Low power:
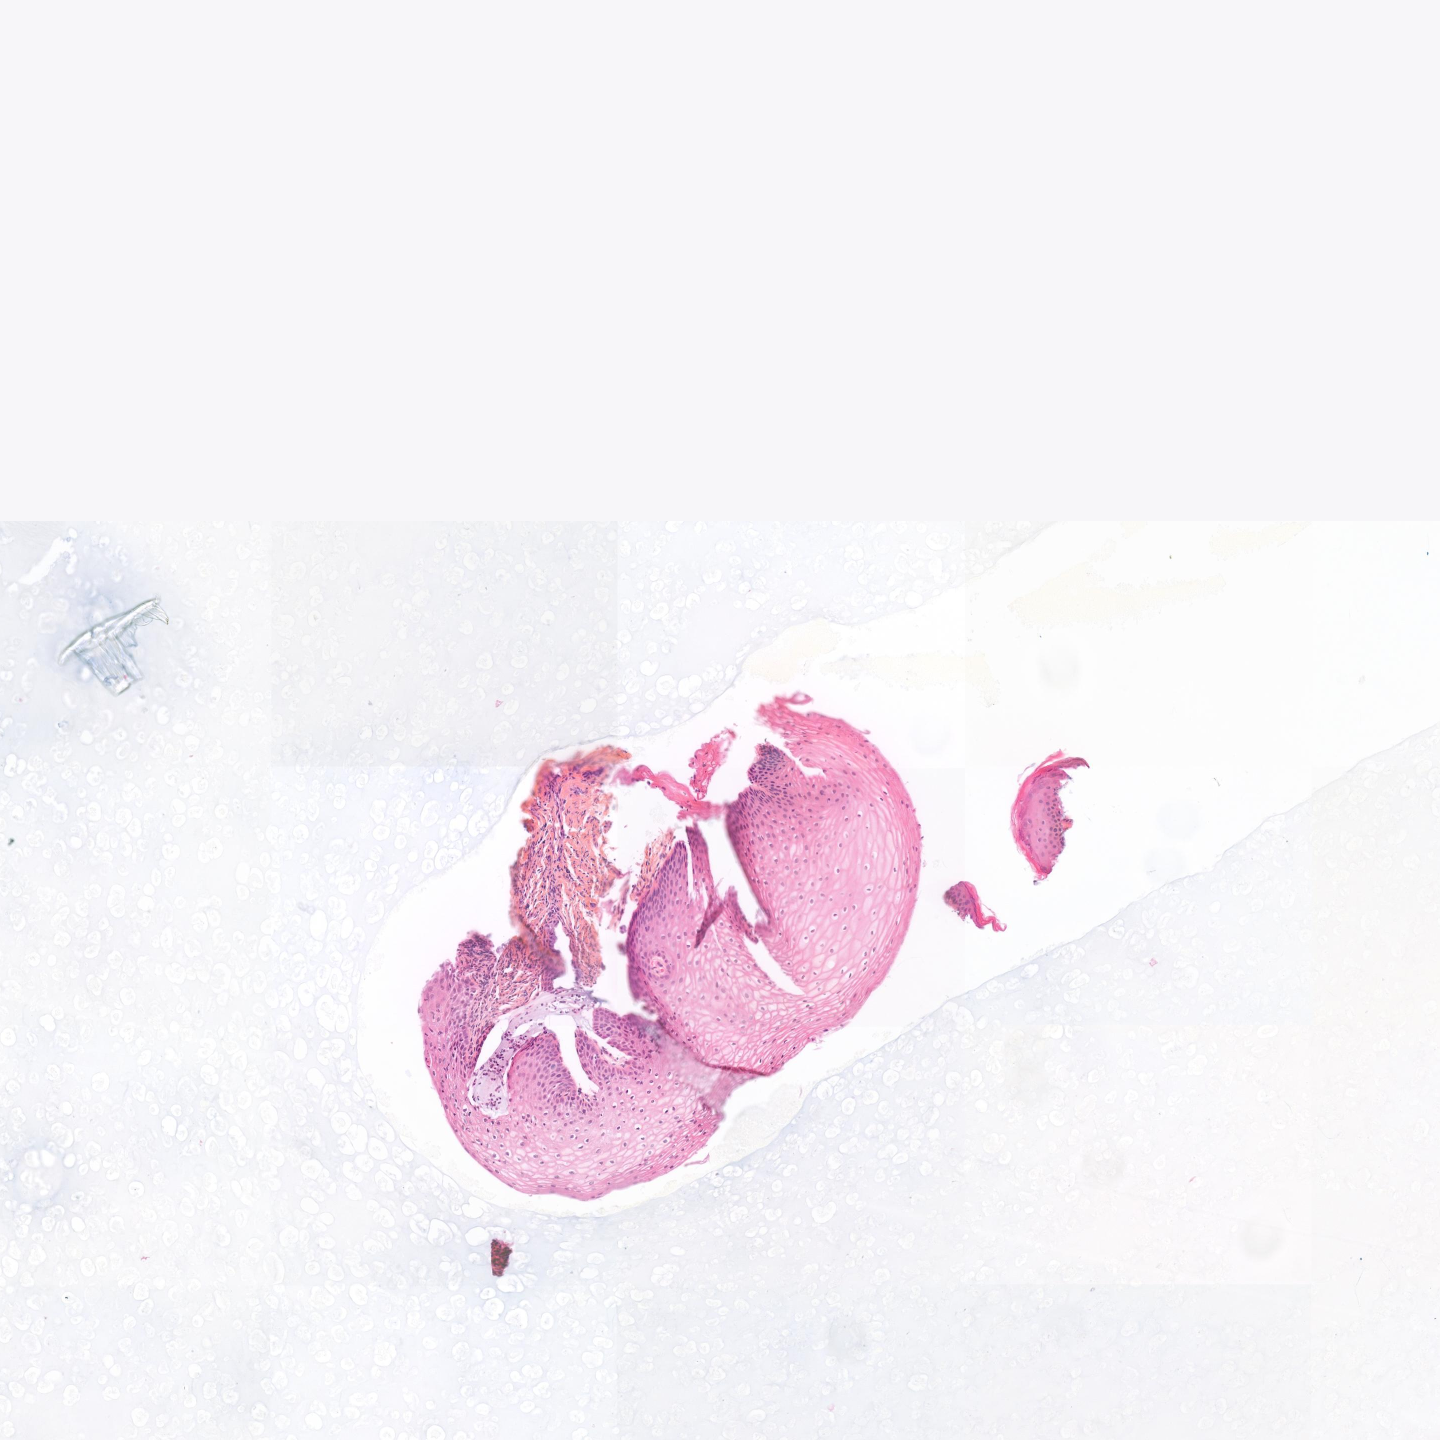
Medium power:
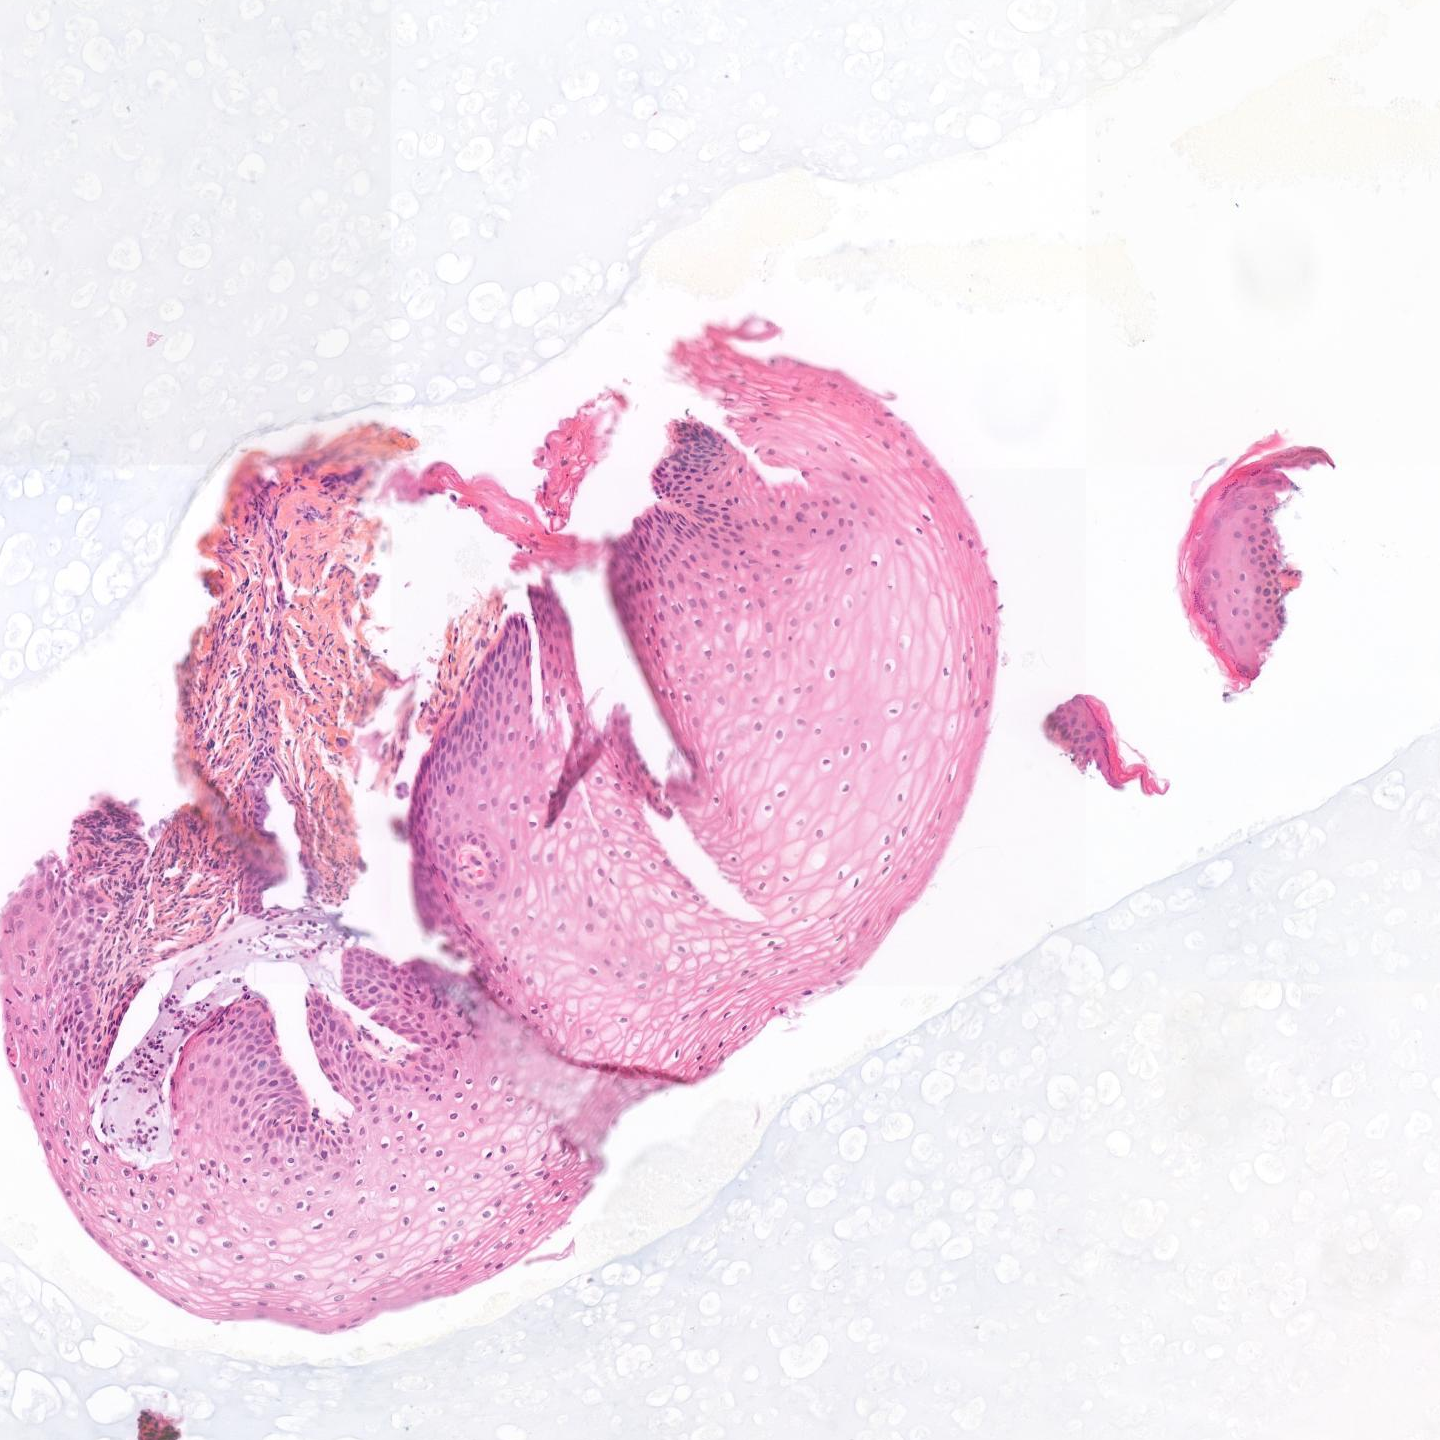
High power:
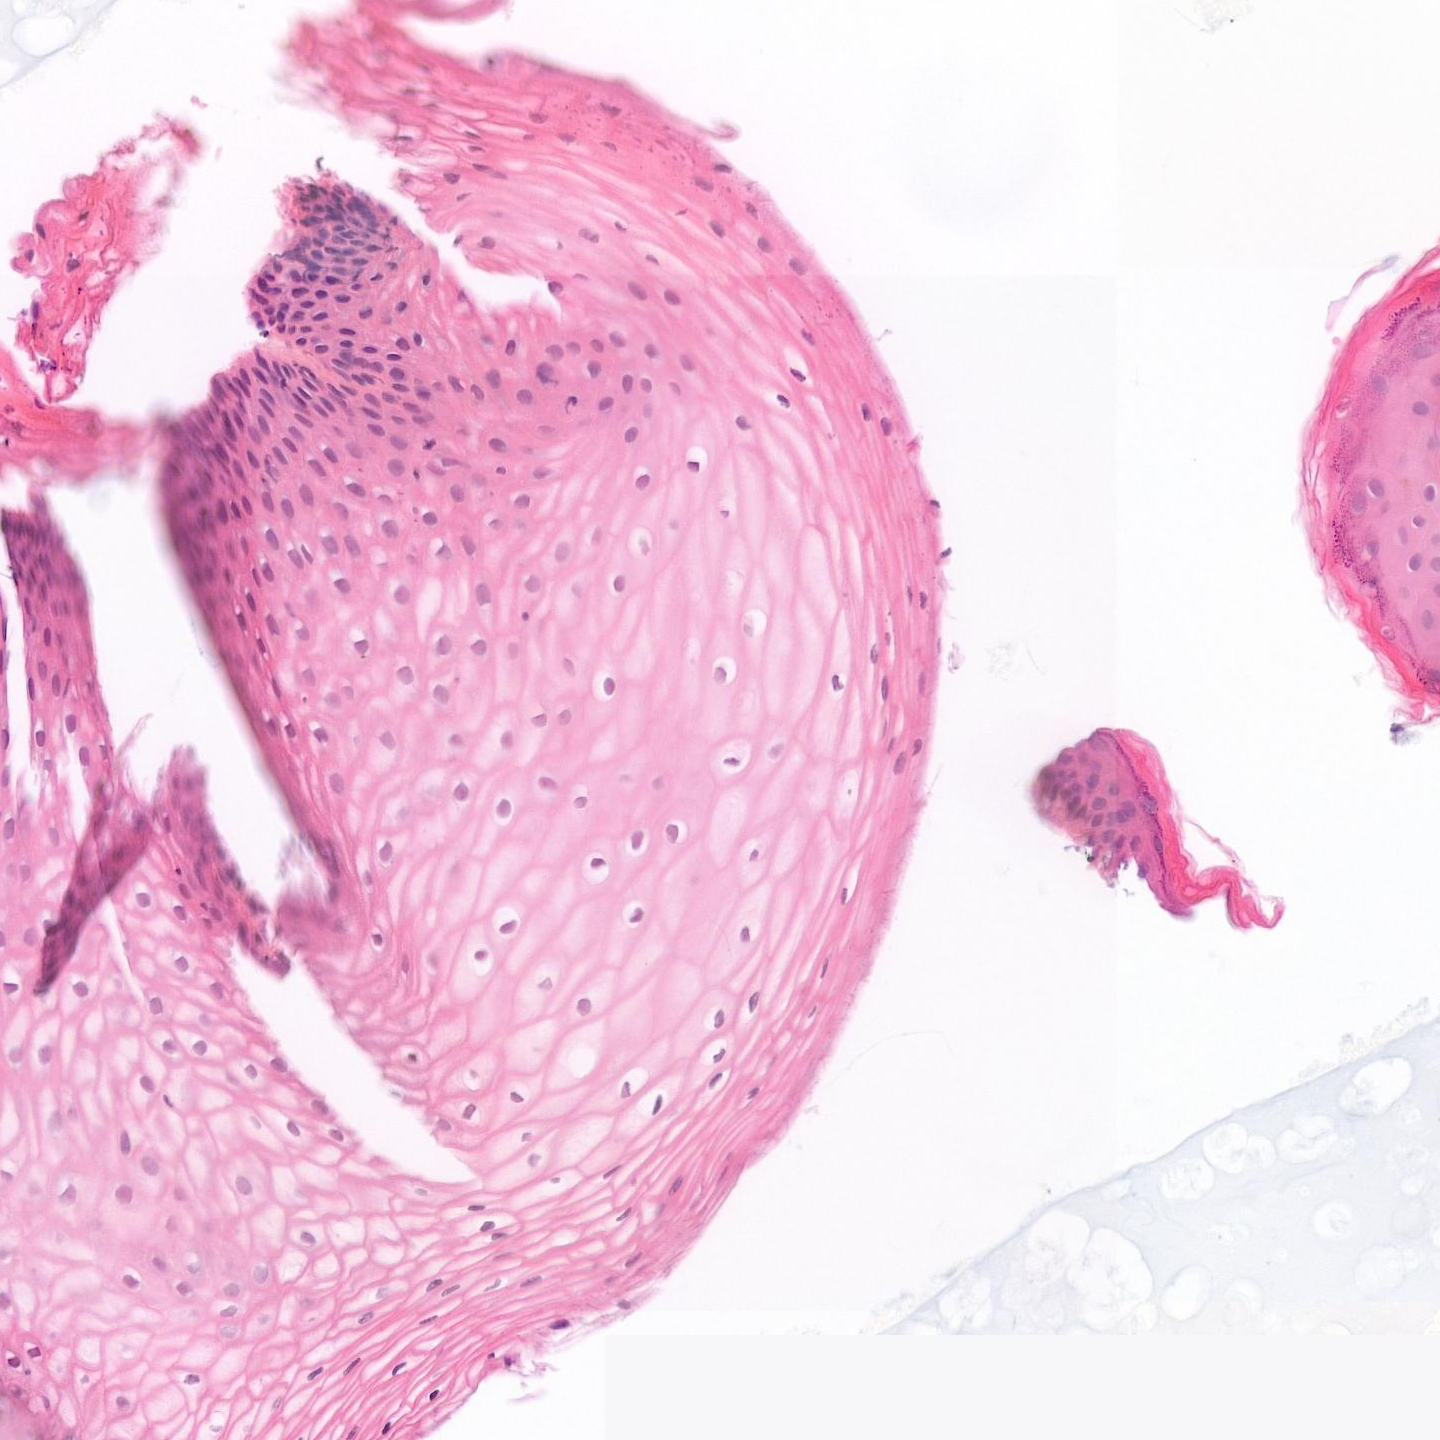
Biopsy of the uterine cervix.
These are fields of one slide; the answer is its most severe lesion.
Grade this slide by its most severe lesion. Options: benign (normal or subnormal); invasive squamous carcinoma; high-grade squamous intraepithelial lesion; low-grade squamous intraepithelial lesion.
Benign (normal or subnormal).